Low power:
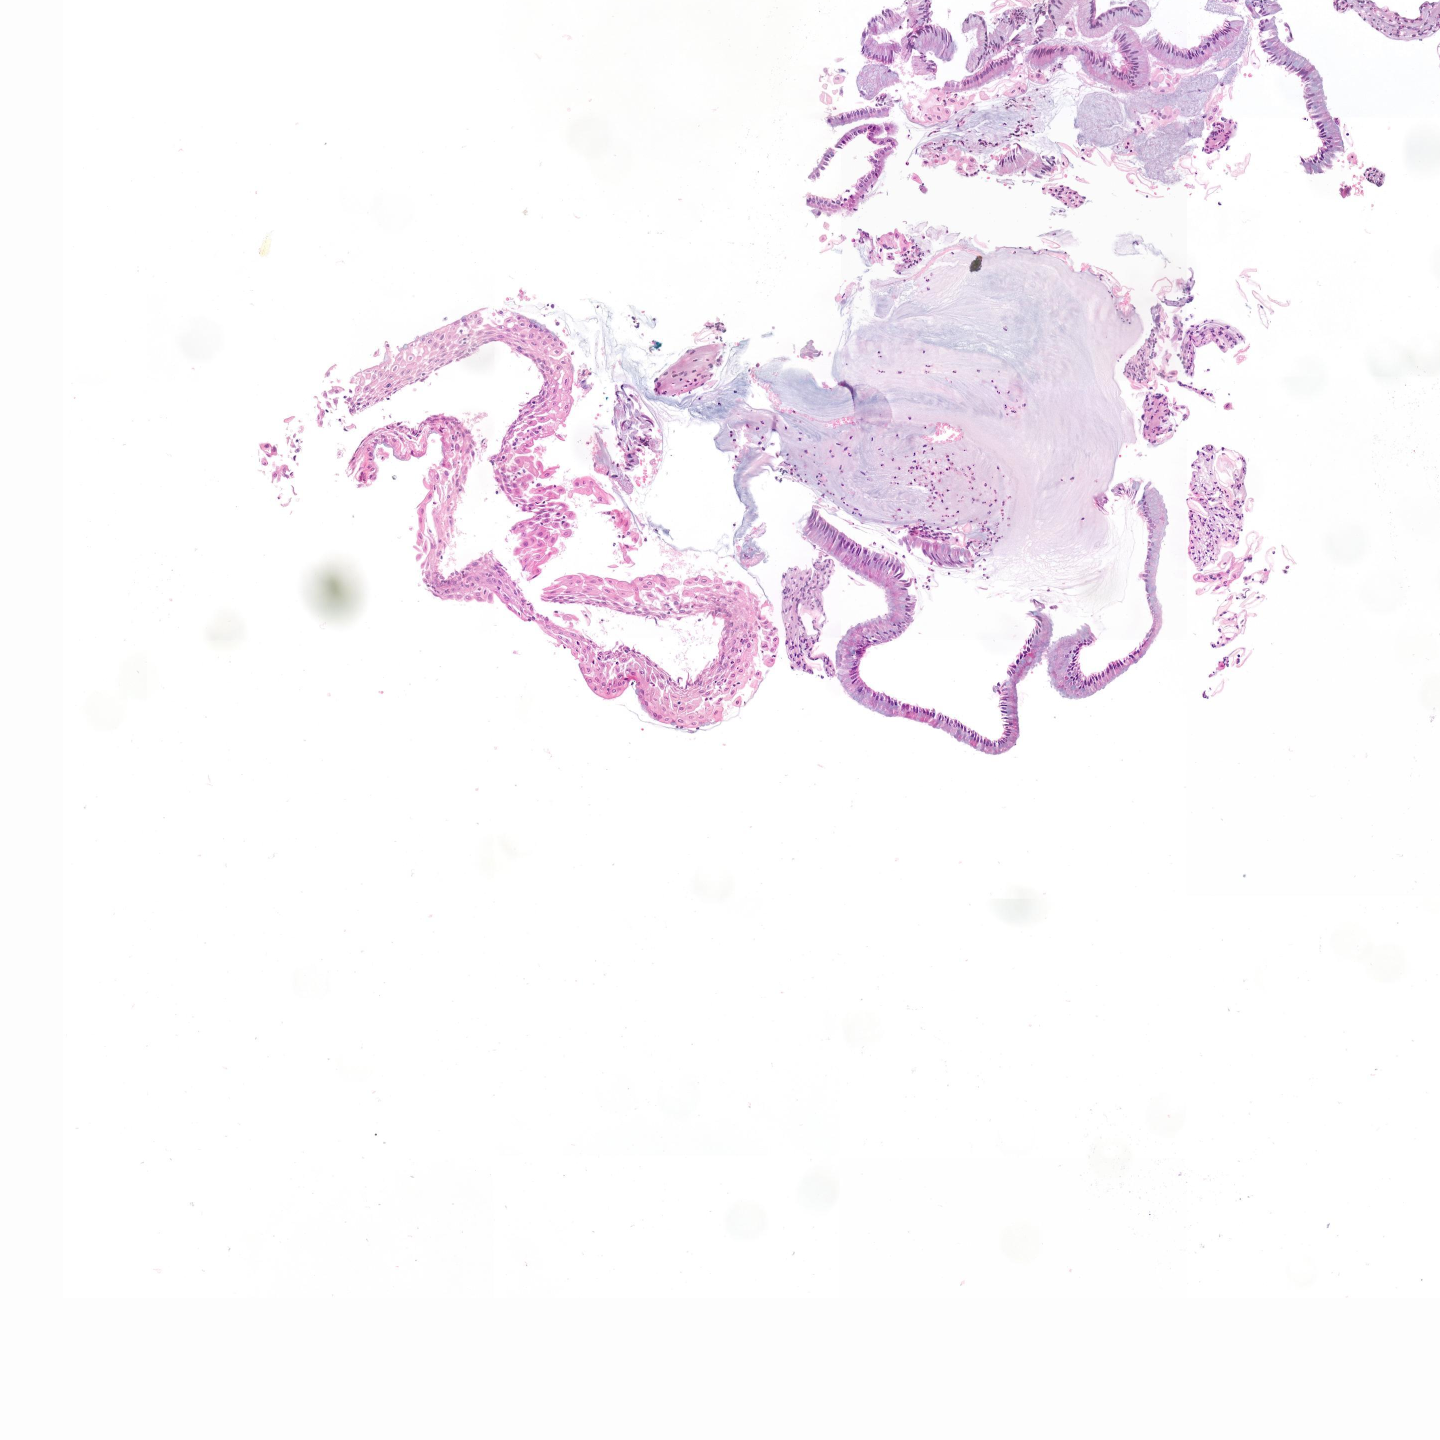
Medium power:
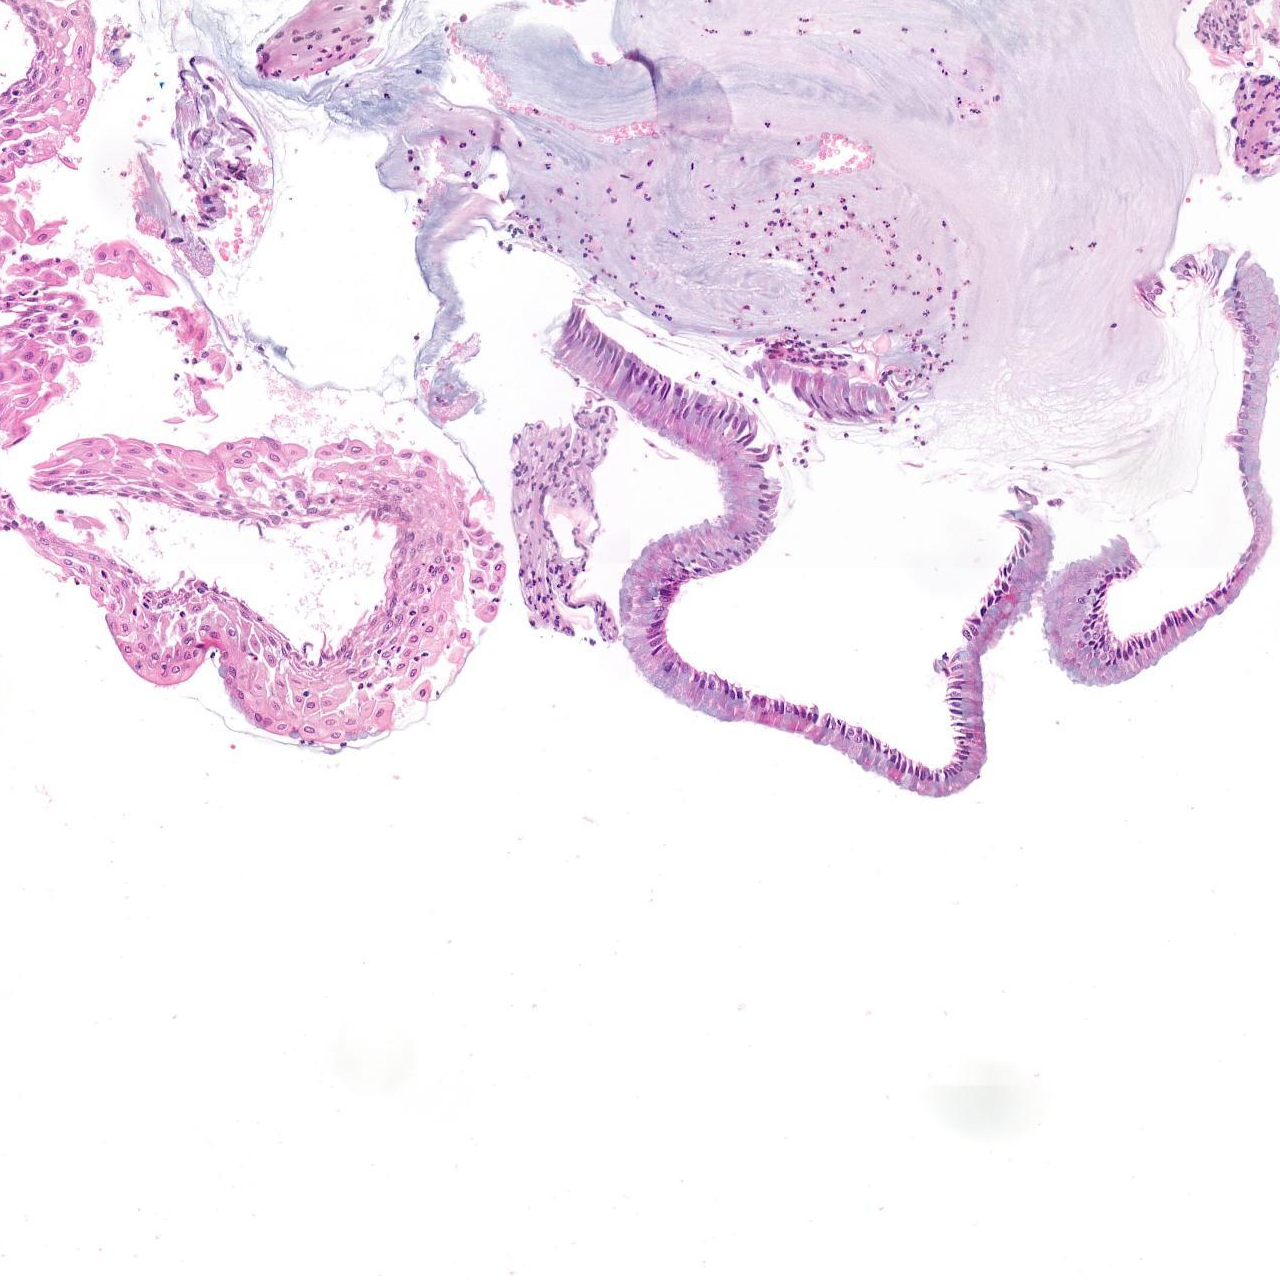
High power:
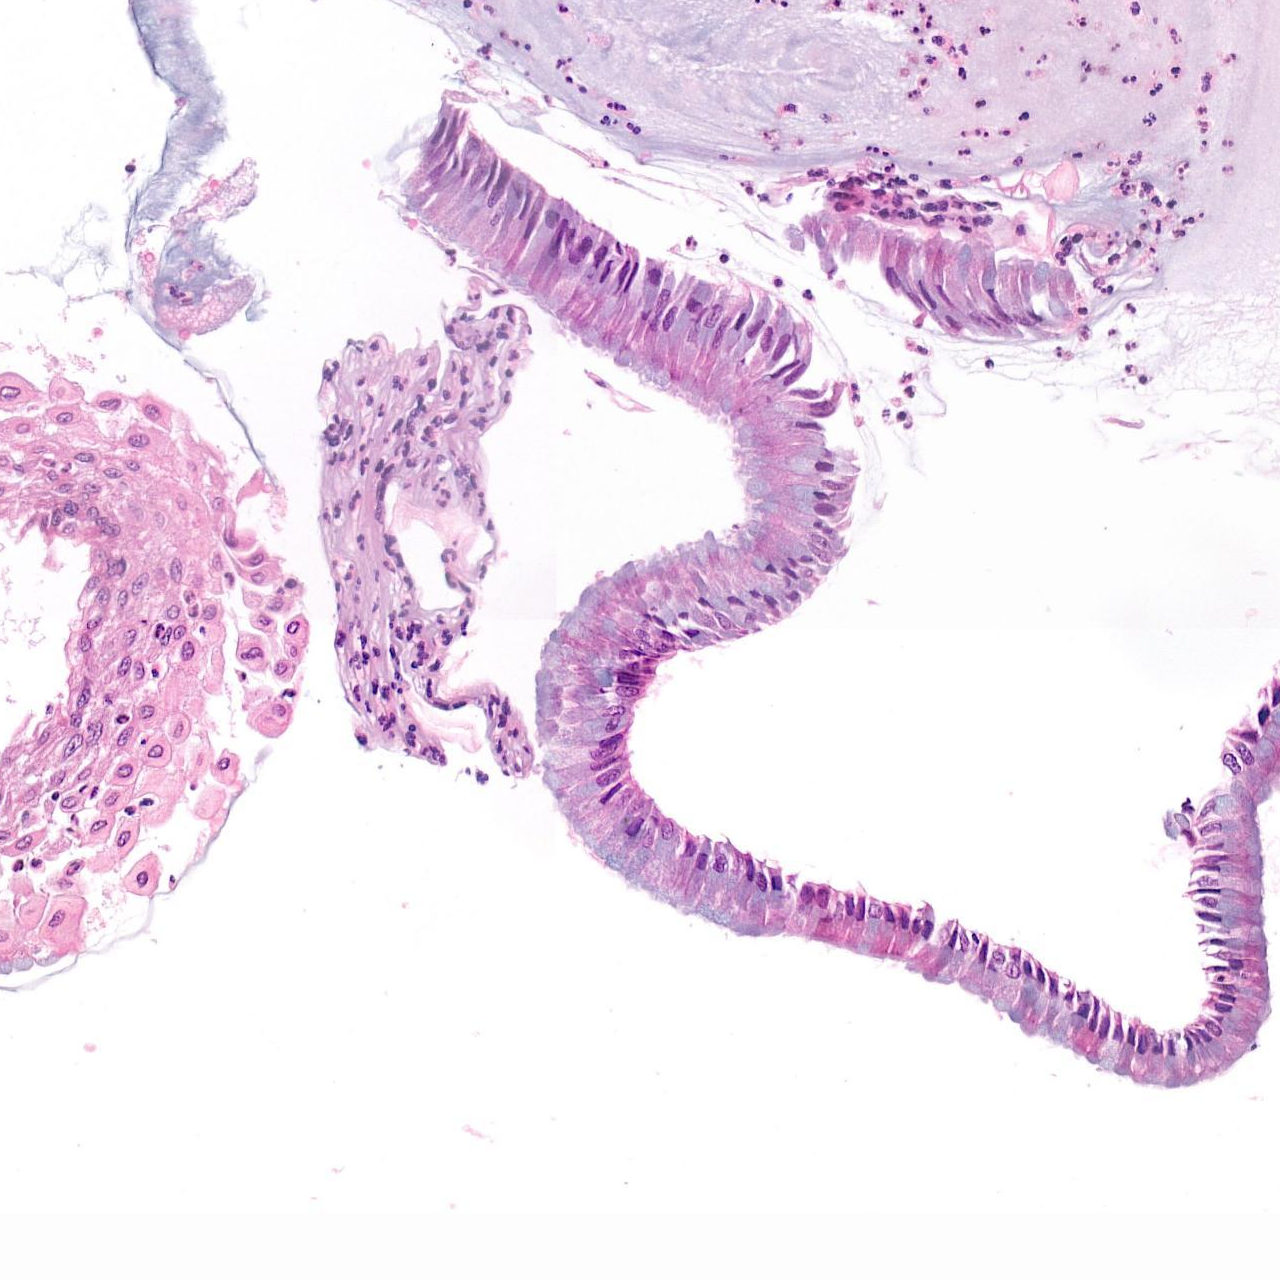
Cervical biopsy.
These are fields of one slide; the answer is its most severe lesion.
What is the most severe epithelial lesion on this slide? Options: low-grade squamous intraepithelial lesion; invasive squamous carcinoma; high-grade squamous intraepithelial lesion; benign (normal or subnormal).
Benign (normal or subnormal).